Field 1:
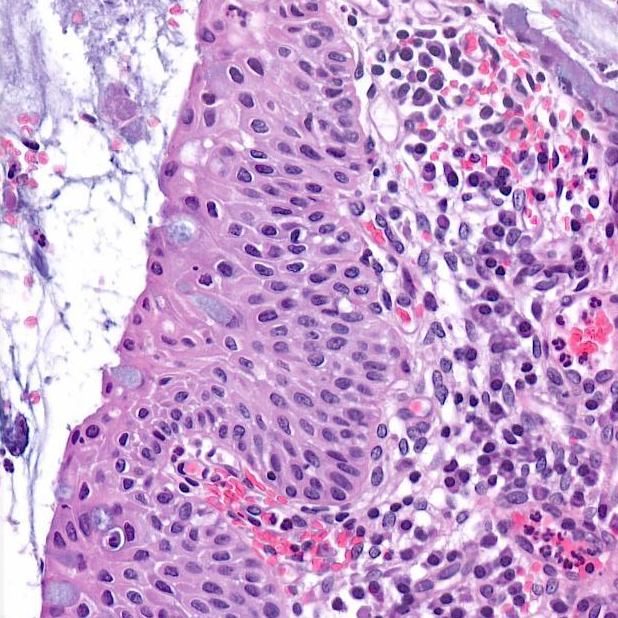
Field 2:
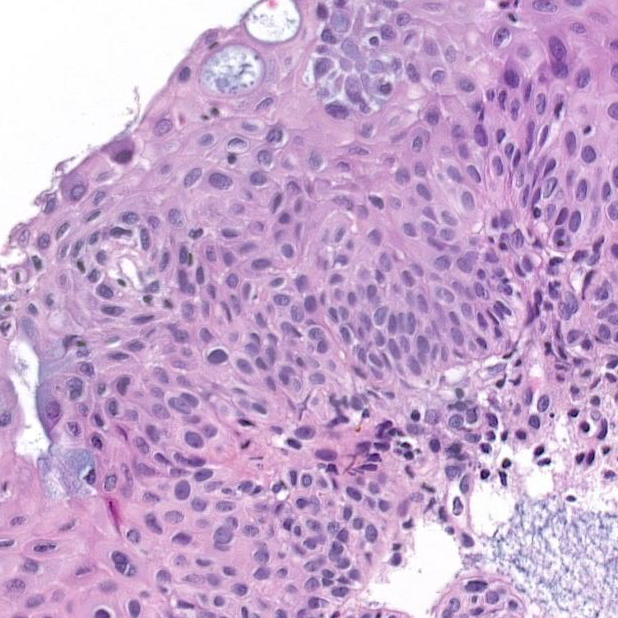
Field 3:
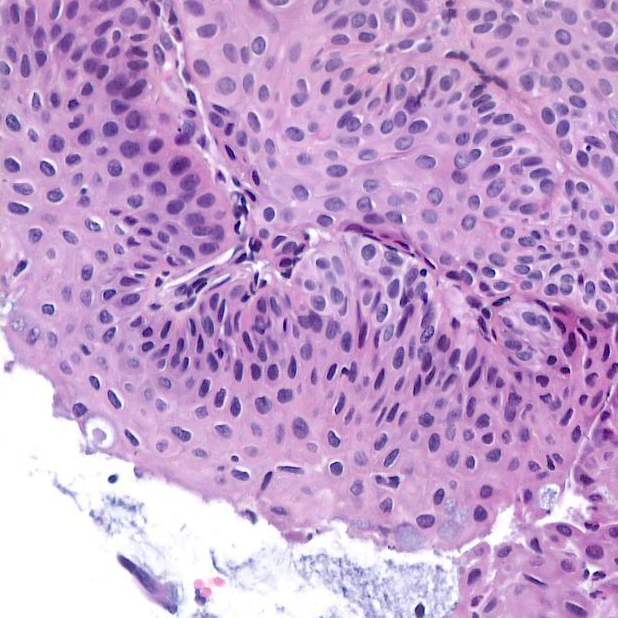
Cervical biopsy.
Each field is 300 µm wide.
Field 1: benign (normal or subnormal).
Field 2: benign (normal or subnormal).
Field 3: benign (normal or subnormal).